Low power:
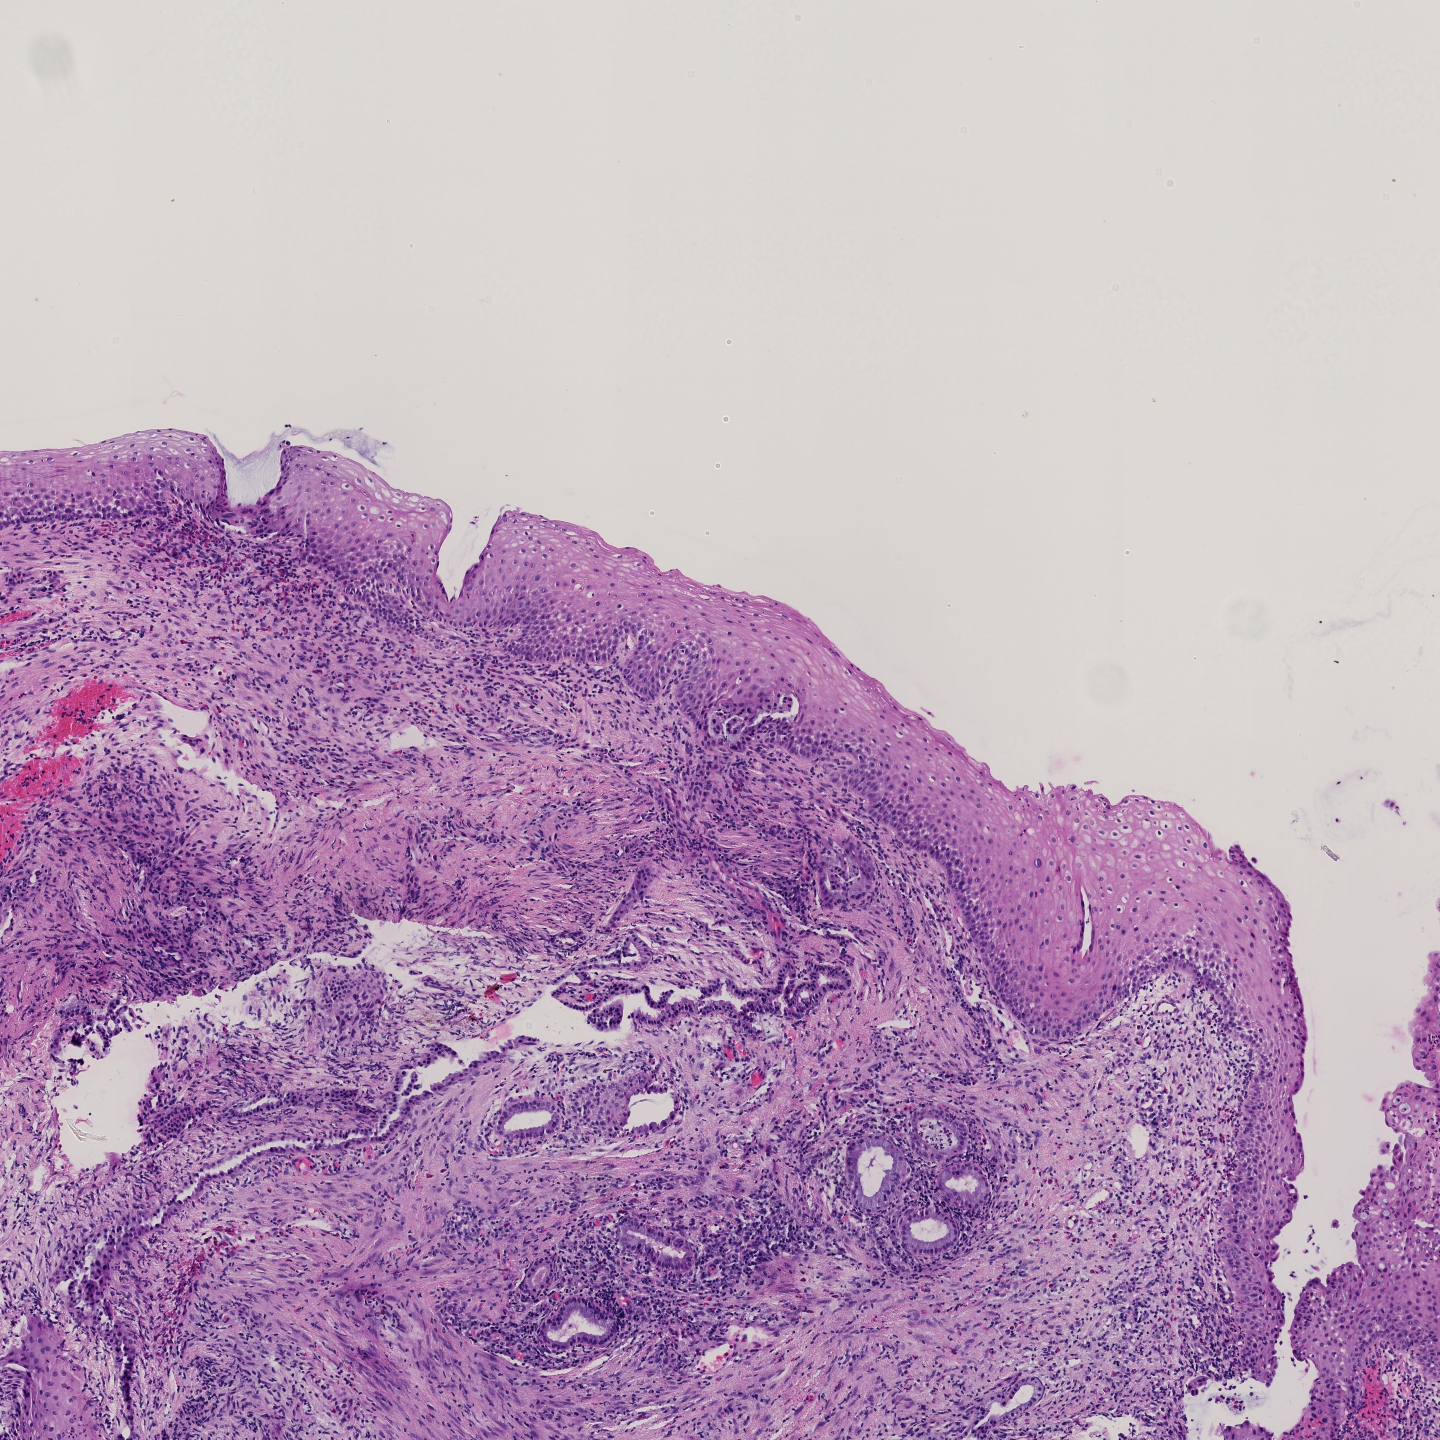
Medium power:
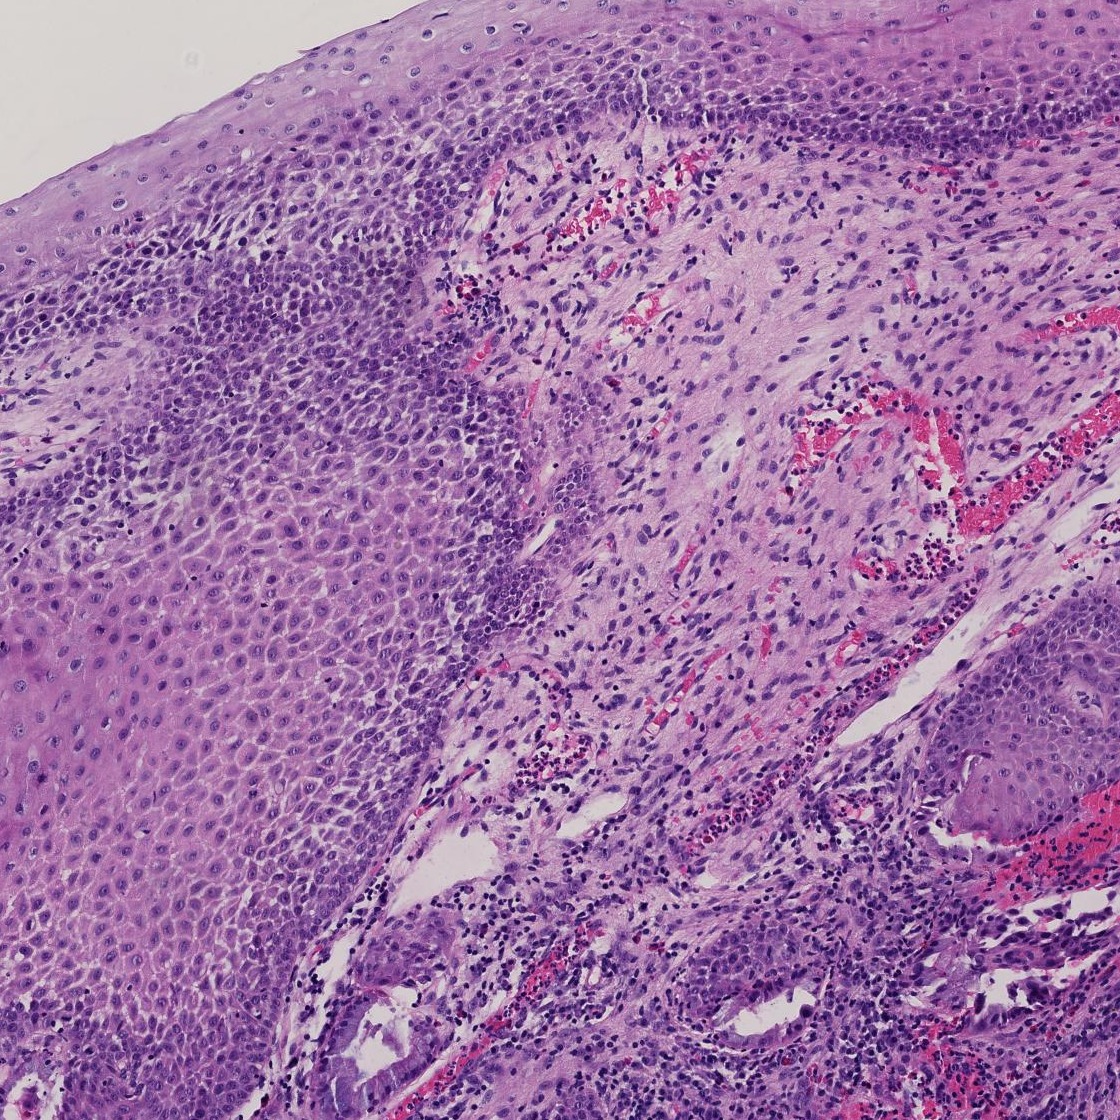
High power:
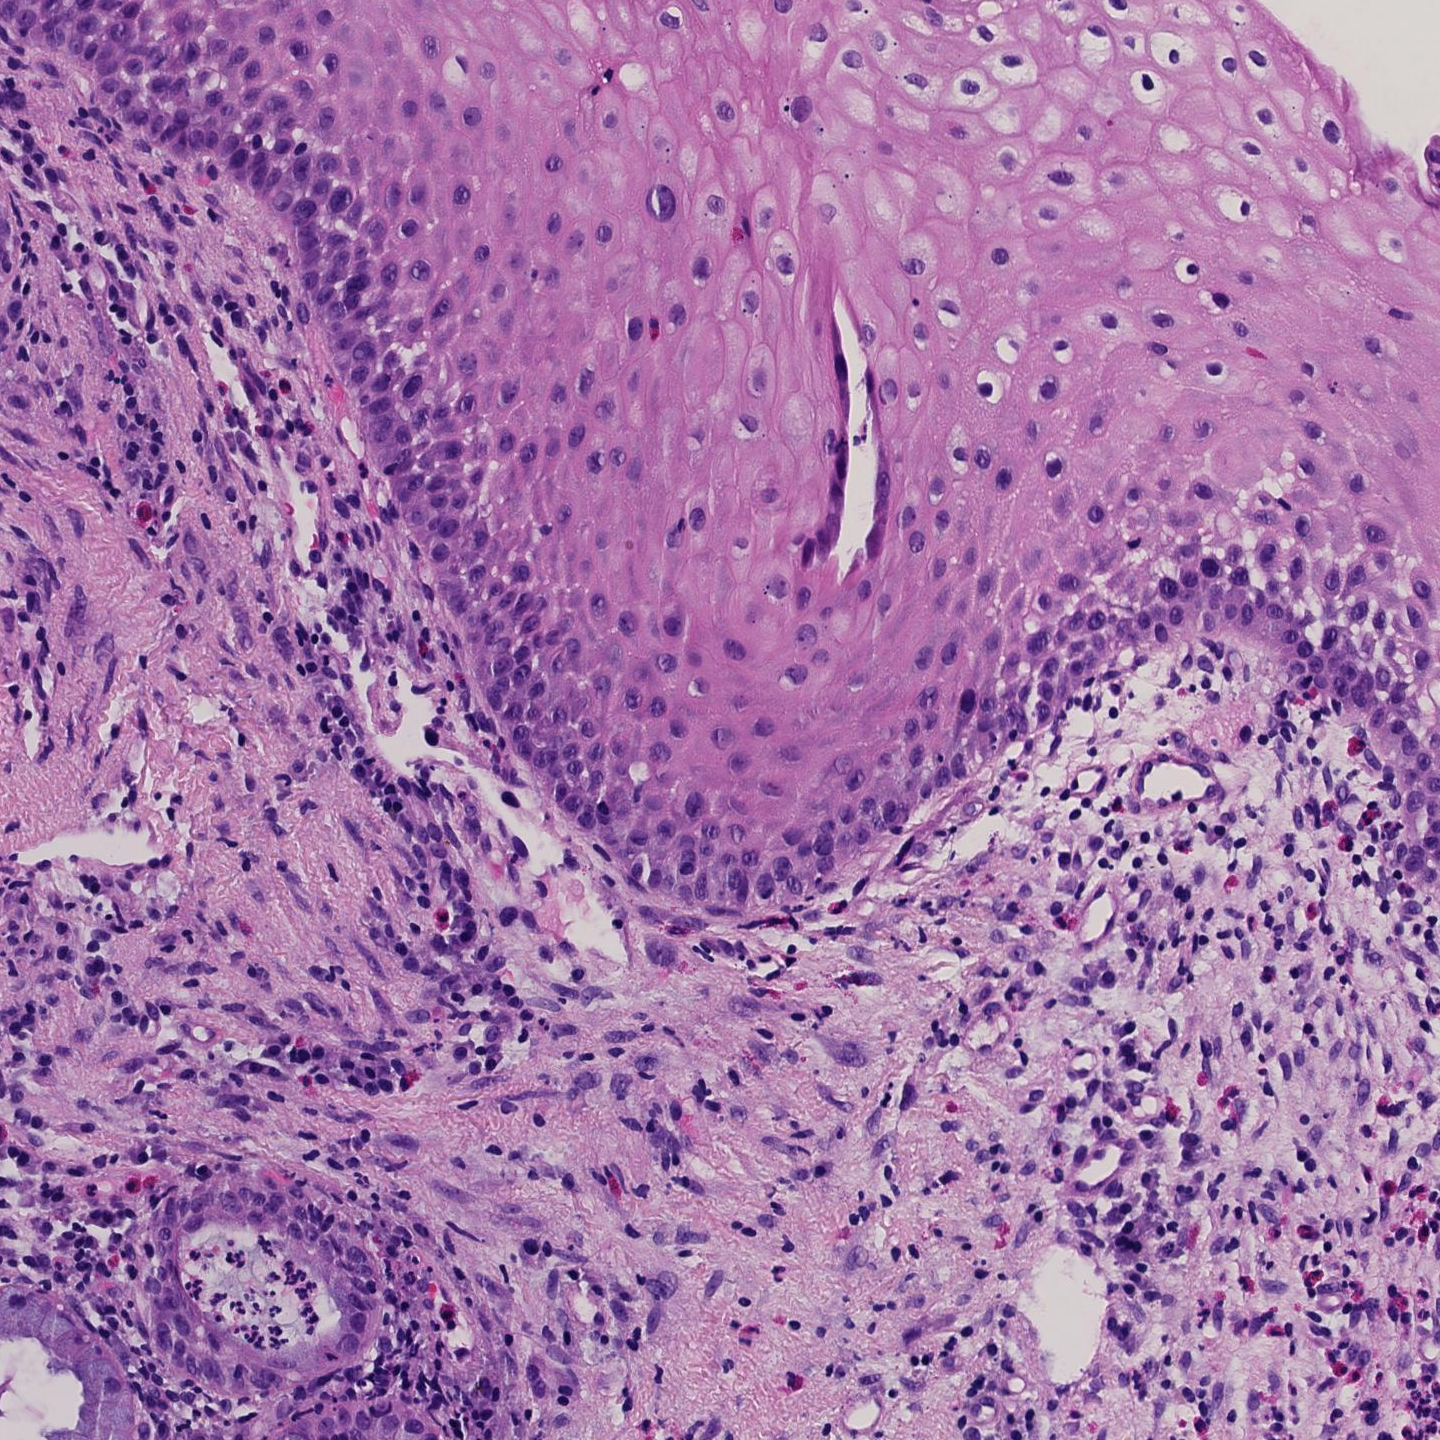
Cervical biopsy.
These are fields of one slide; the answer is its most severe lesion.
Most severe finding on the slide: benign.